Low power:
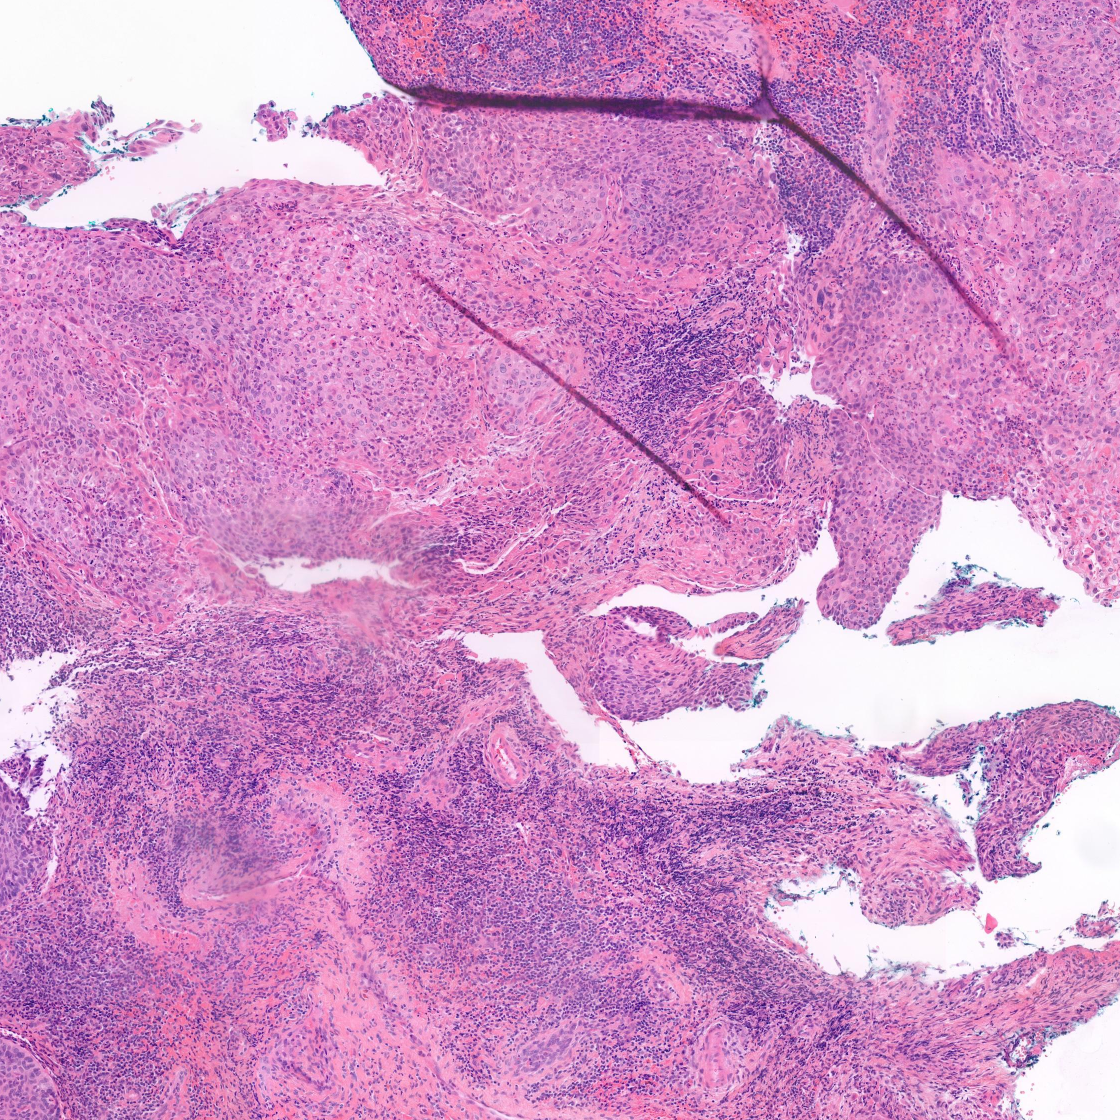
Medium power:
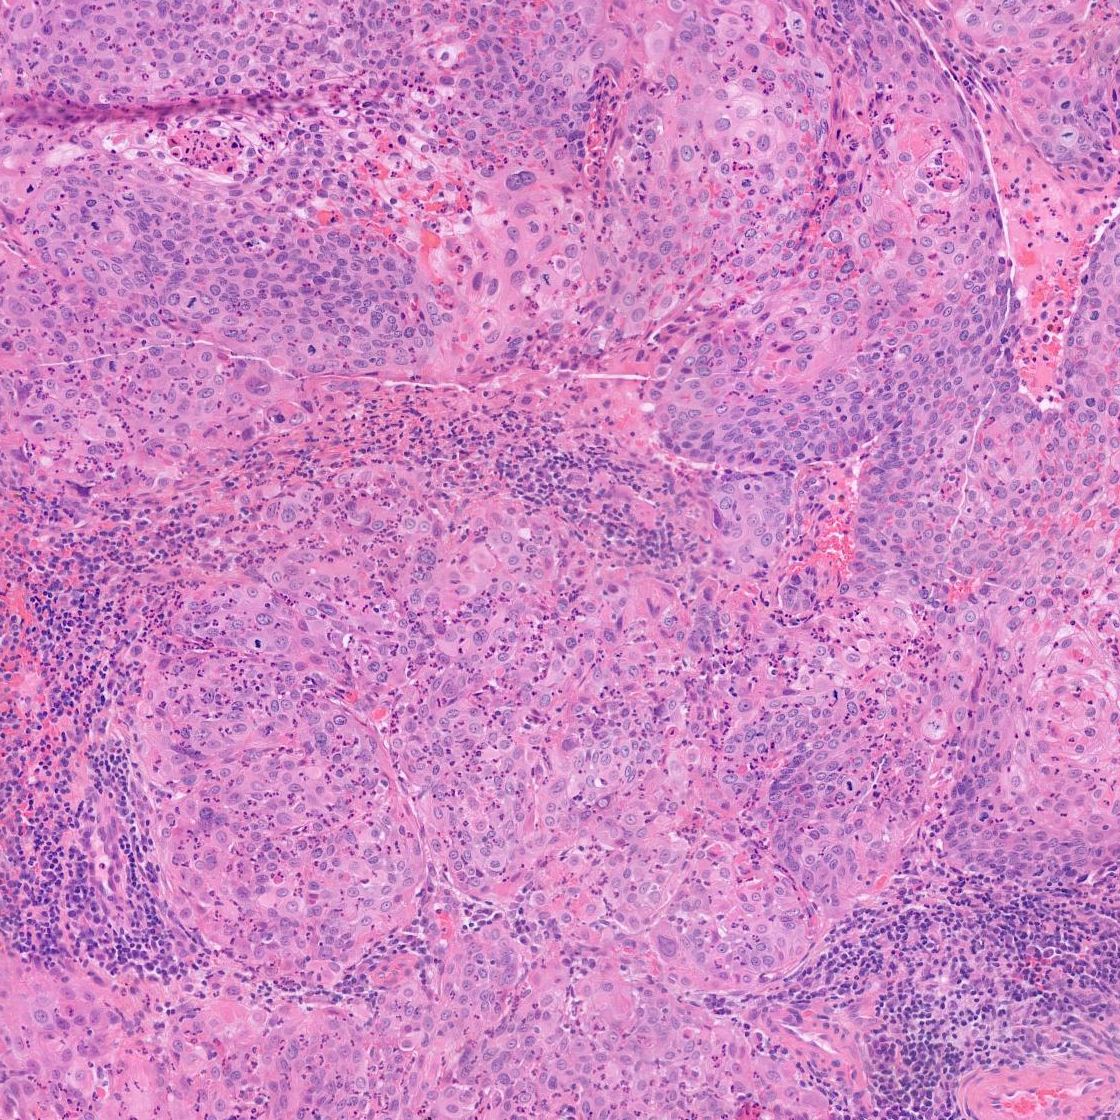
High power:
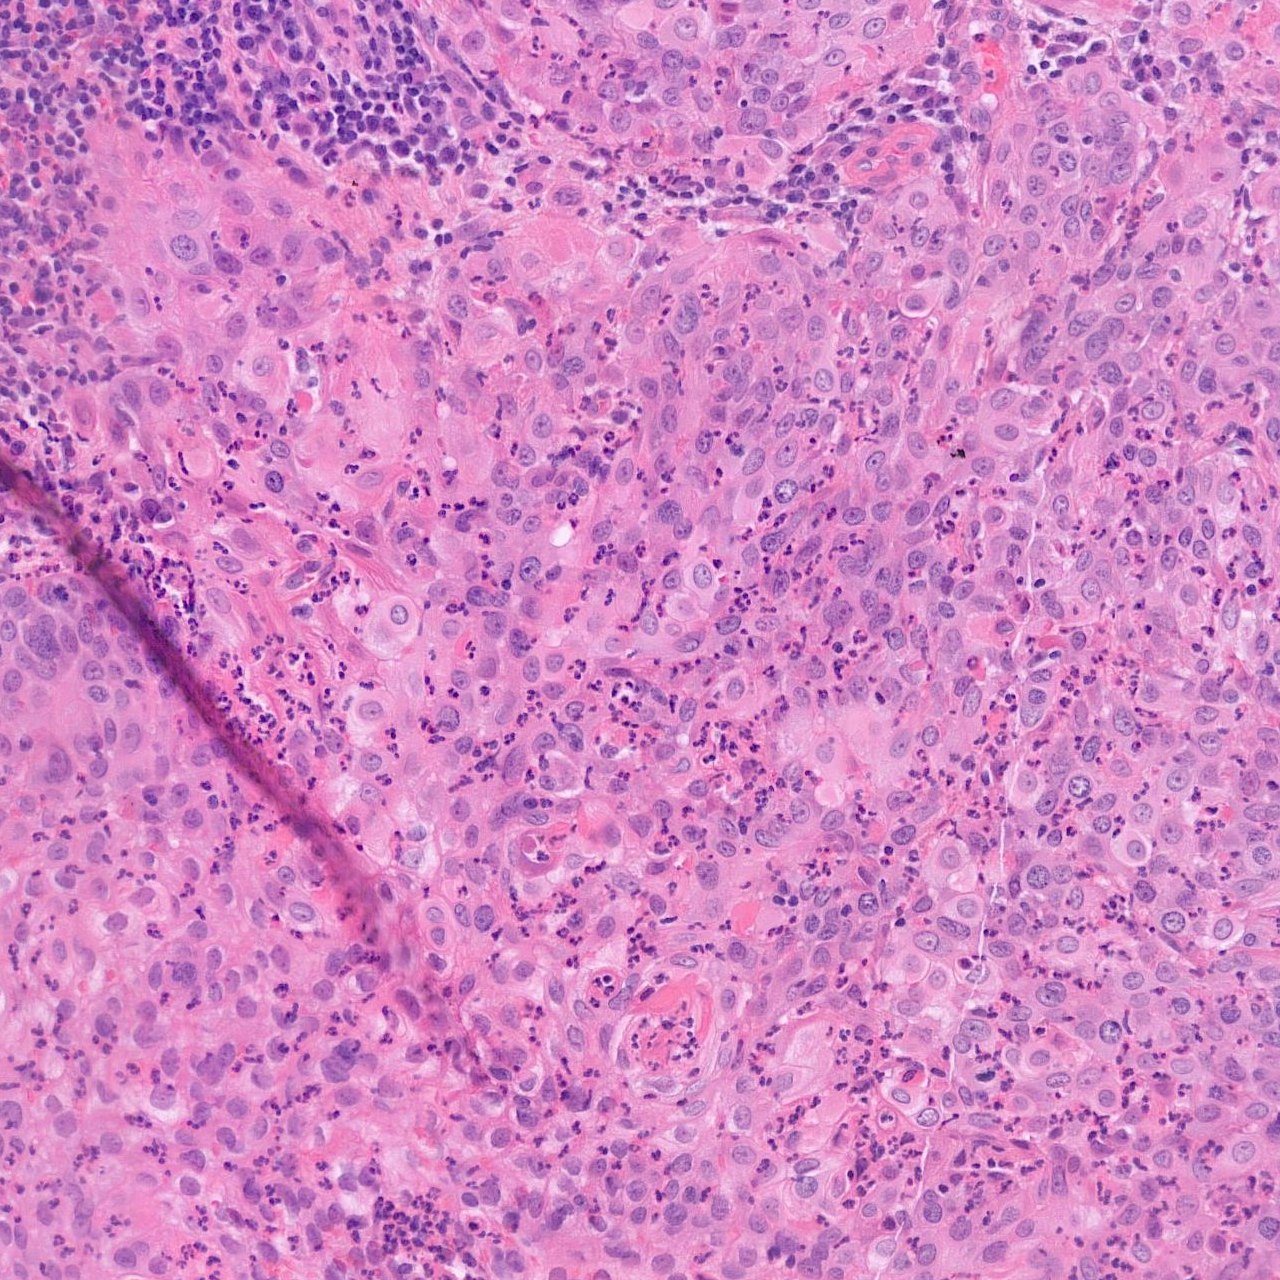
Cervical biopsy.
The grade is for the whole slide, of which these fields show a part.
Most severe finding on the slide: invasive cancer (squamous carcinoma).